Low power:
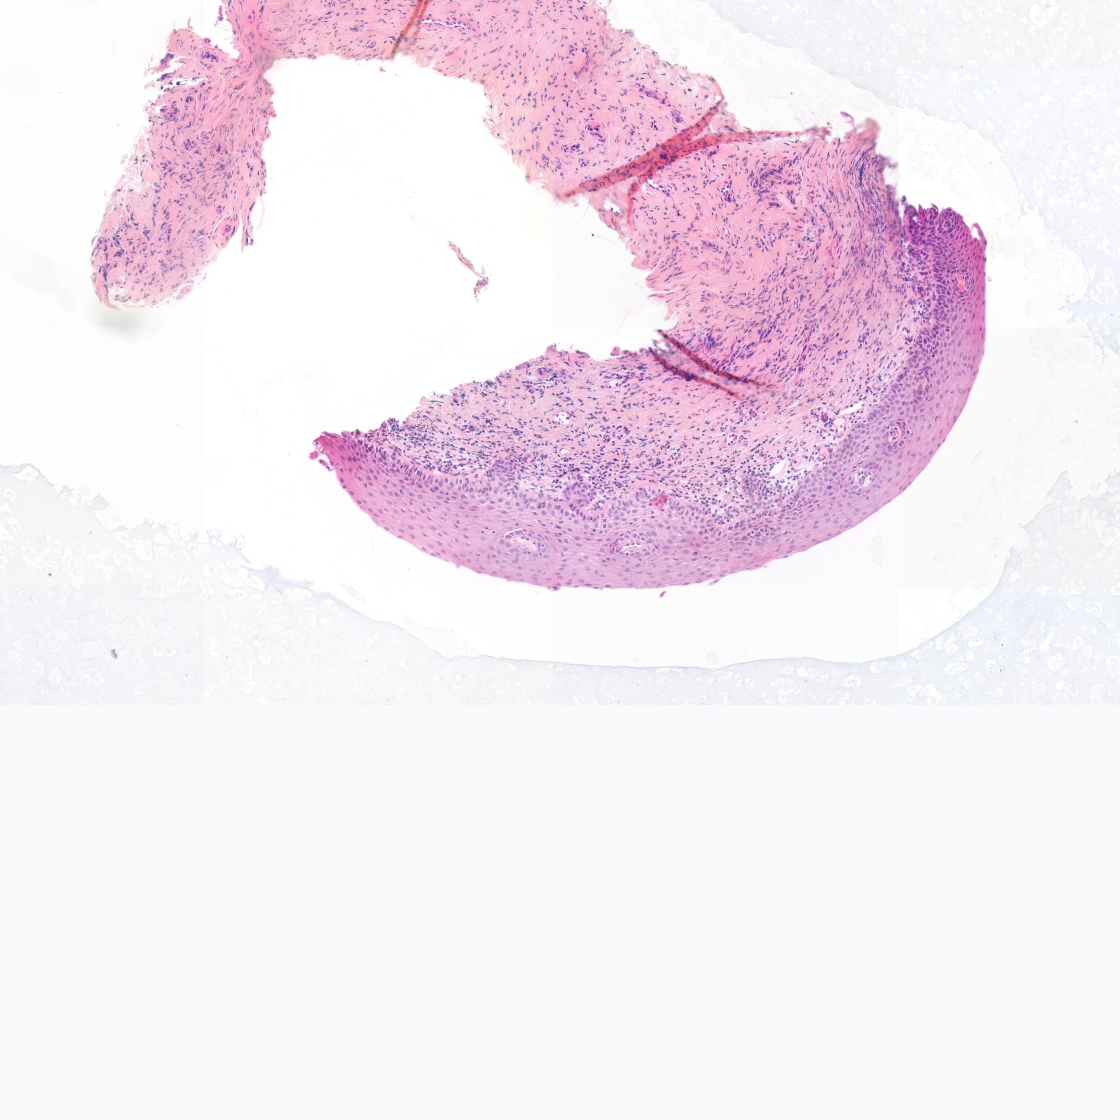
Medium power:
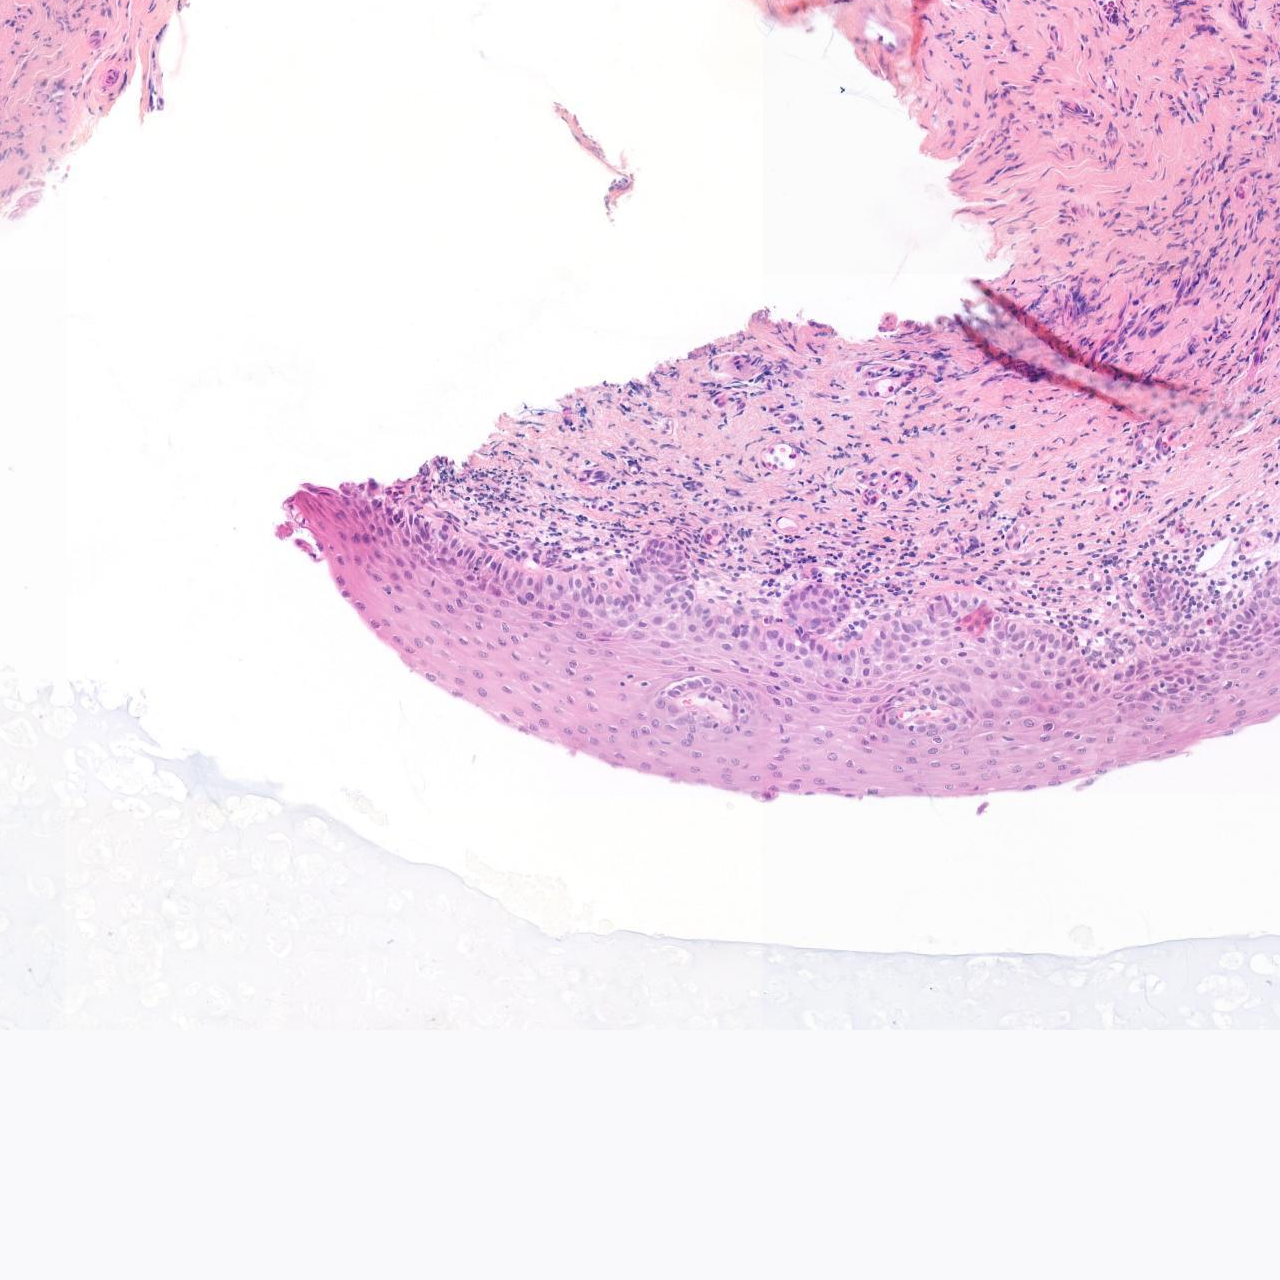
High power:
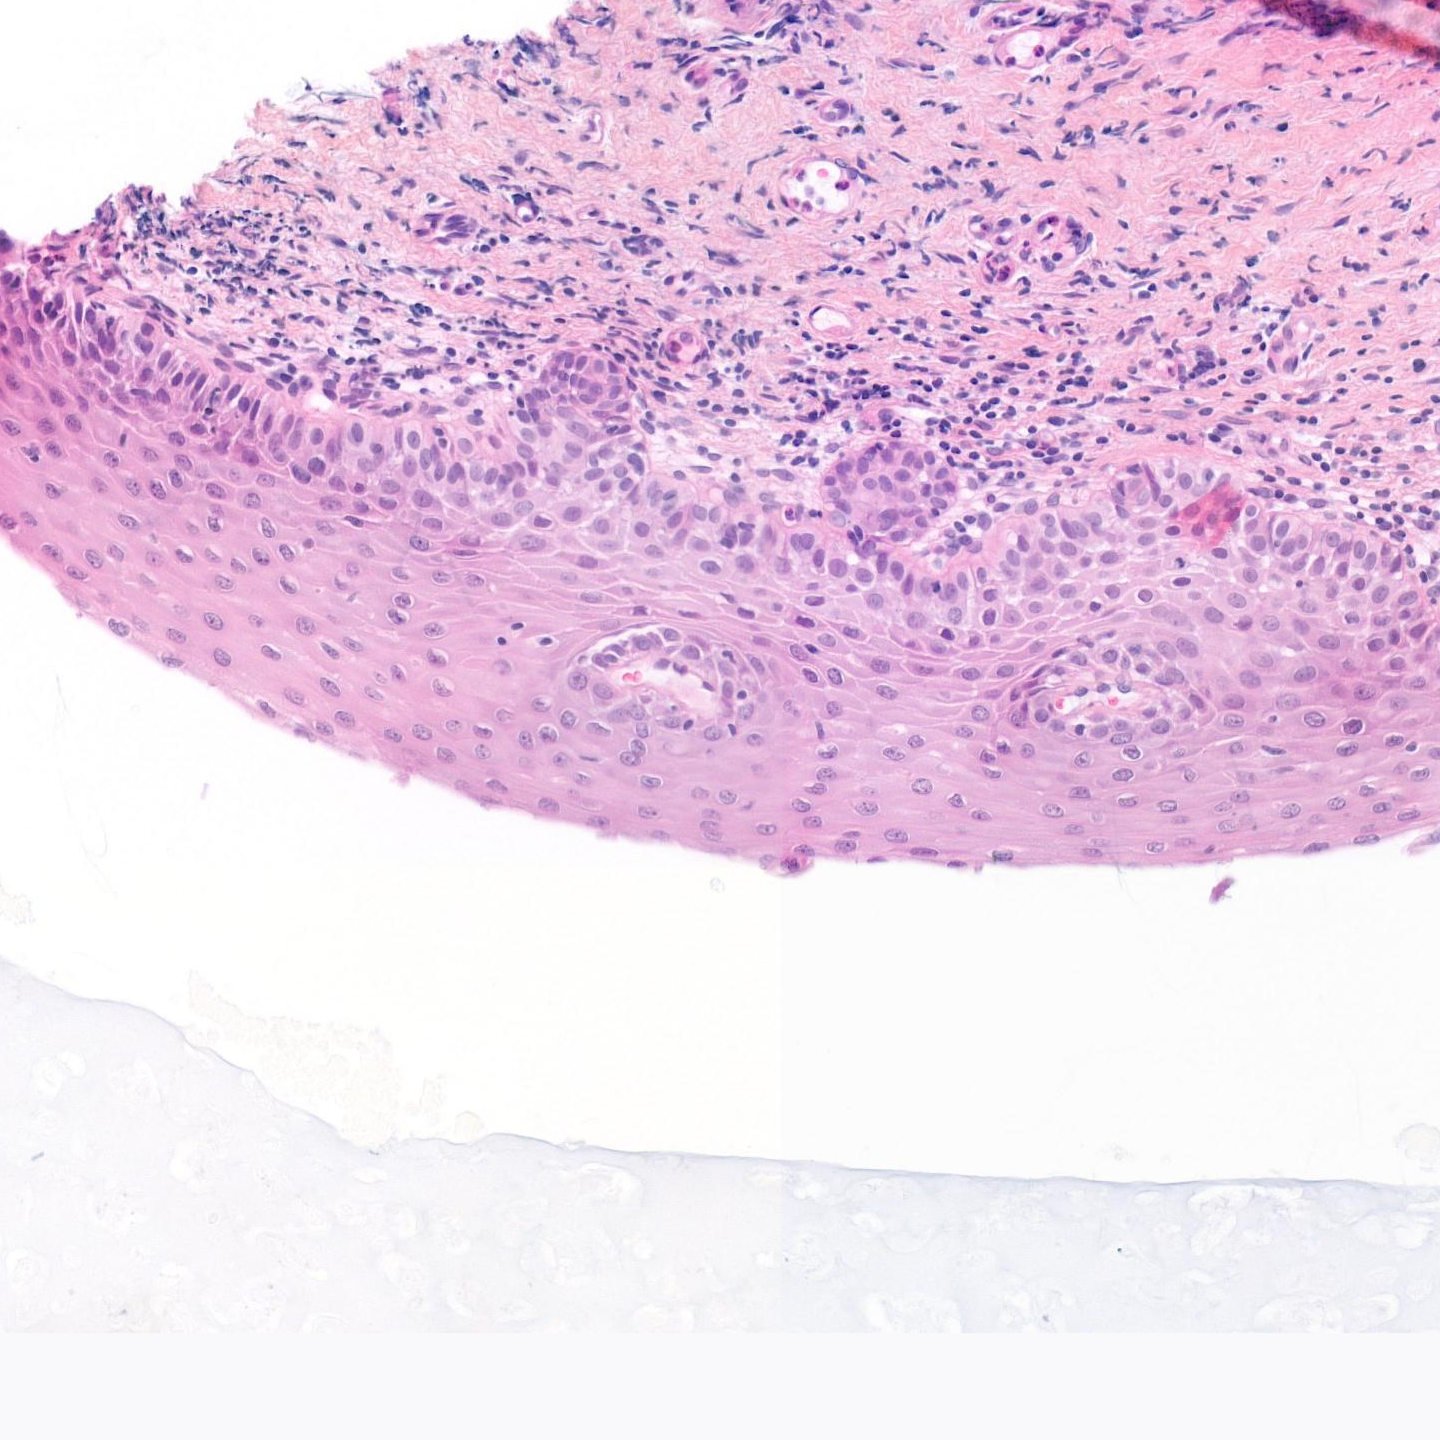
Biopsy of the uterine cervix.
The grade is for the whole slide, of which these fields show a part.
Slide grade: benign (normal or subnormal).